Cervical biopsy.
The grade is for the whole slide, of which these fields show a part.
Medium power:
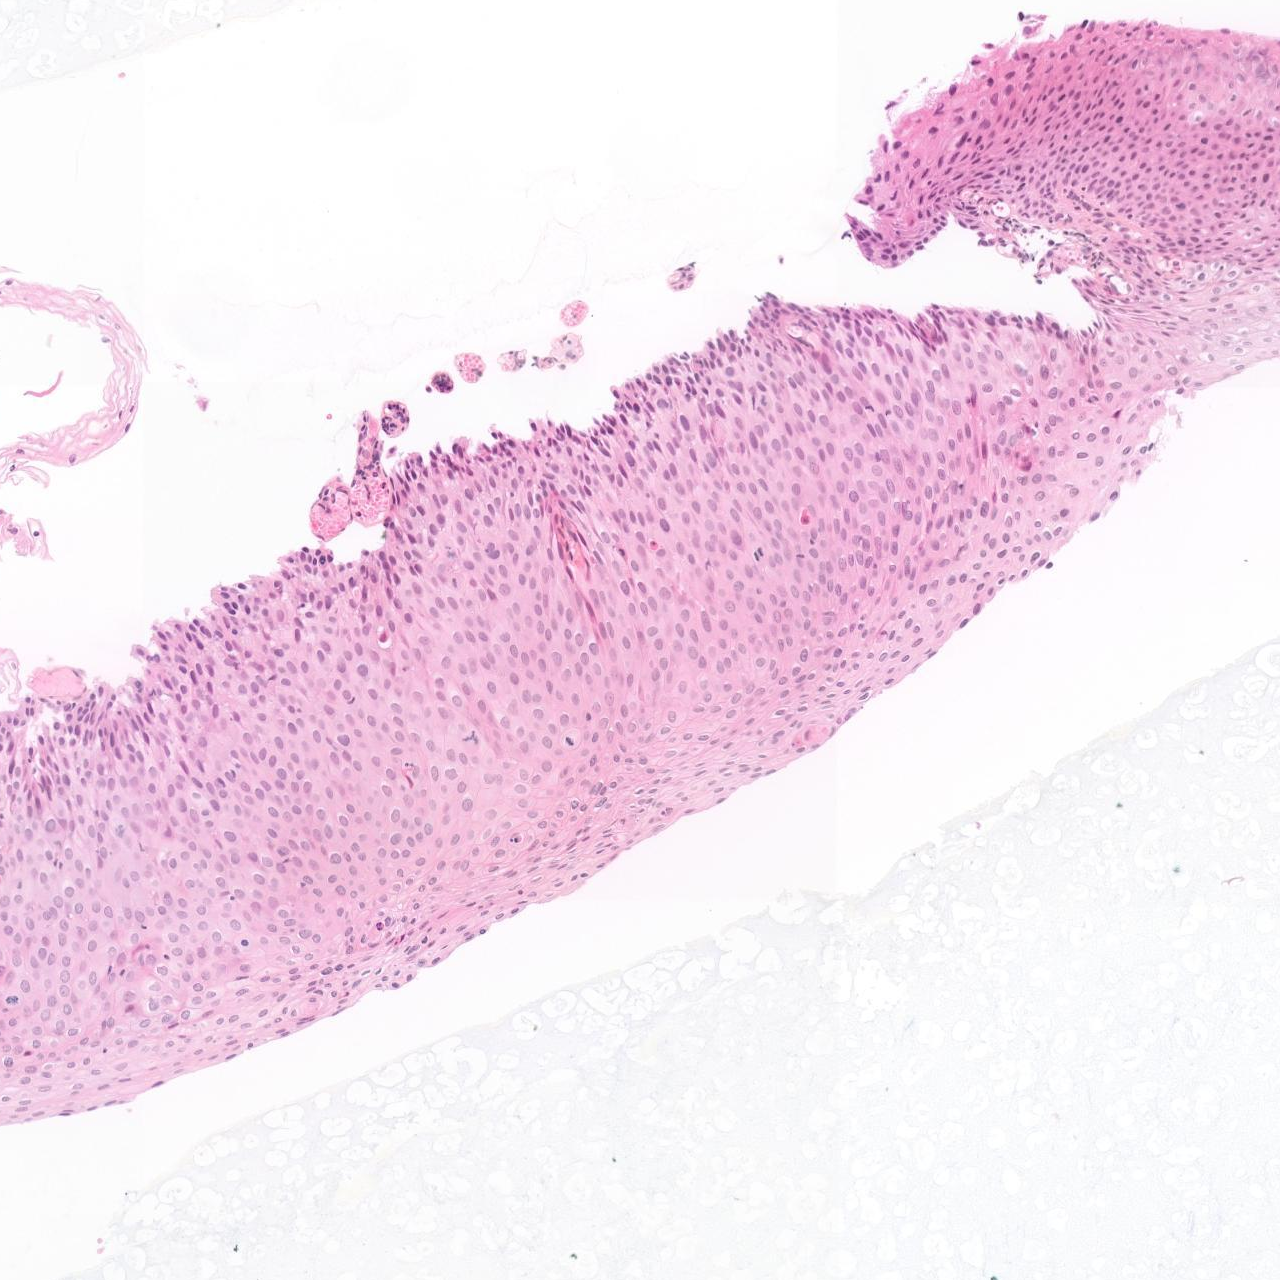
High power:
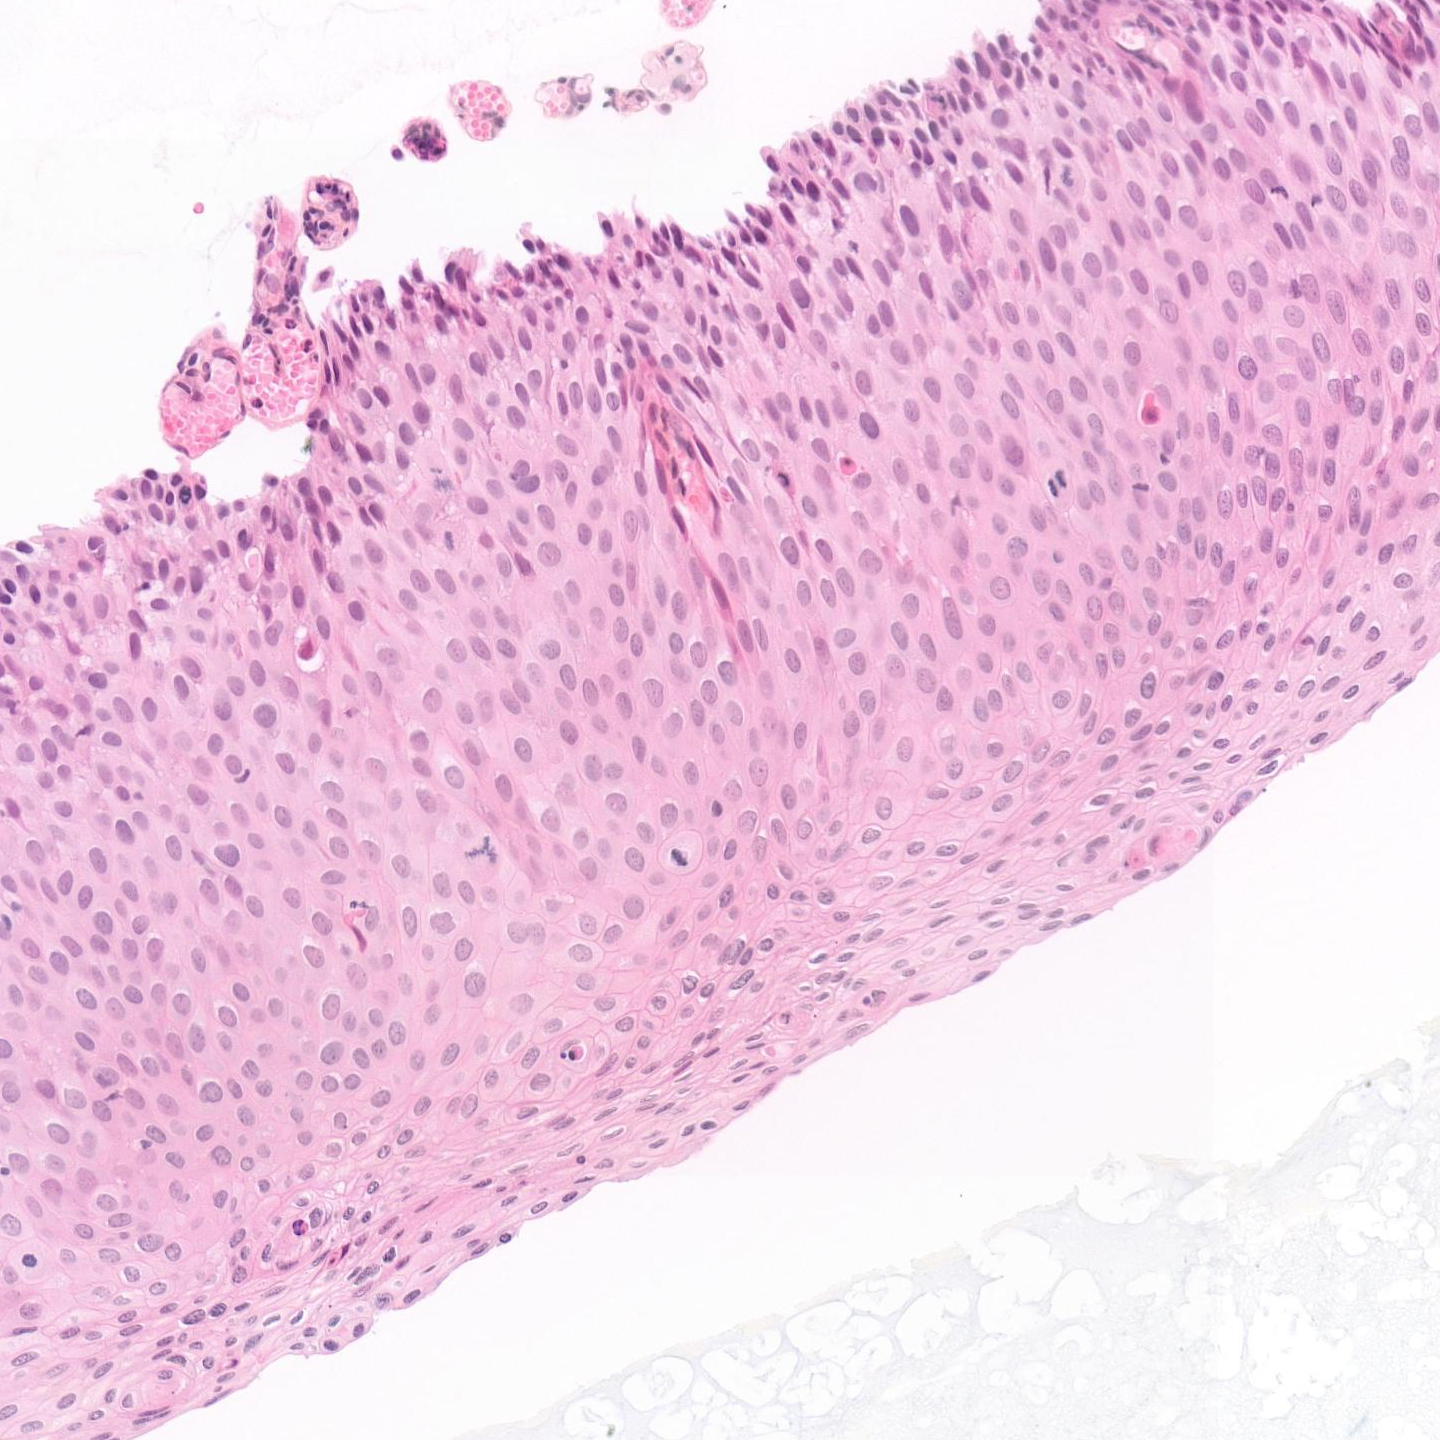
HSIL (high-grade squamous intraepithelial lesion).